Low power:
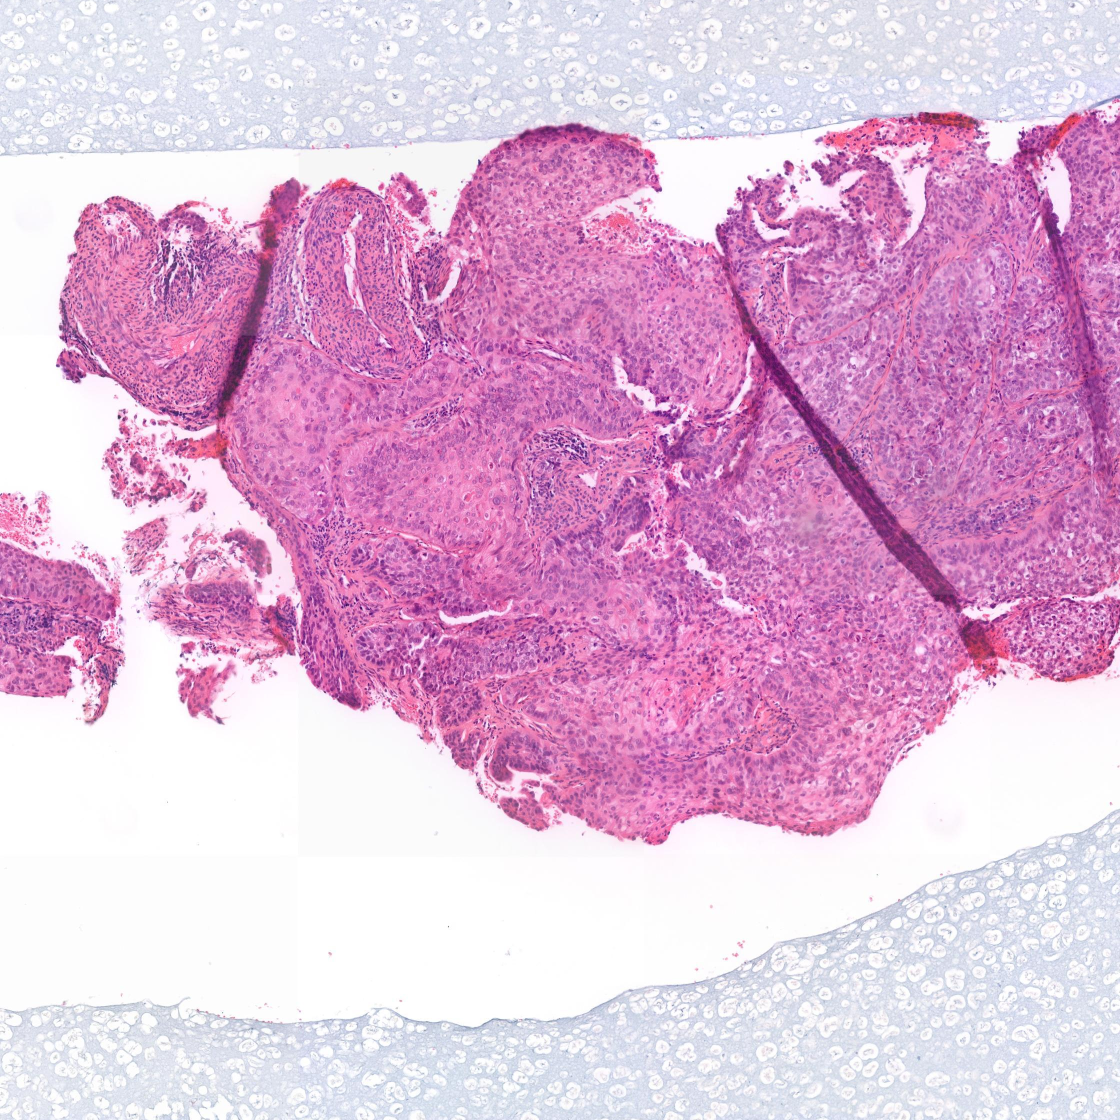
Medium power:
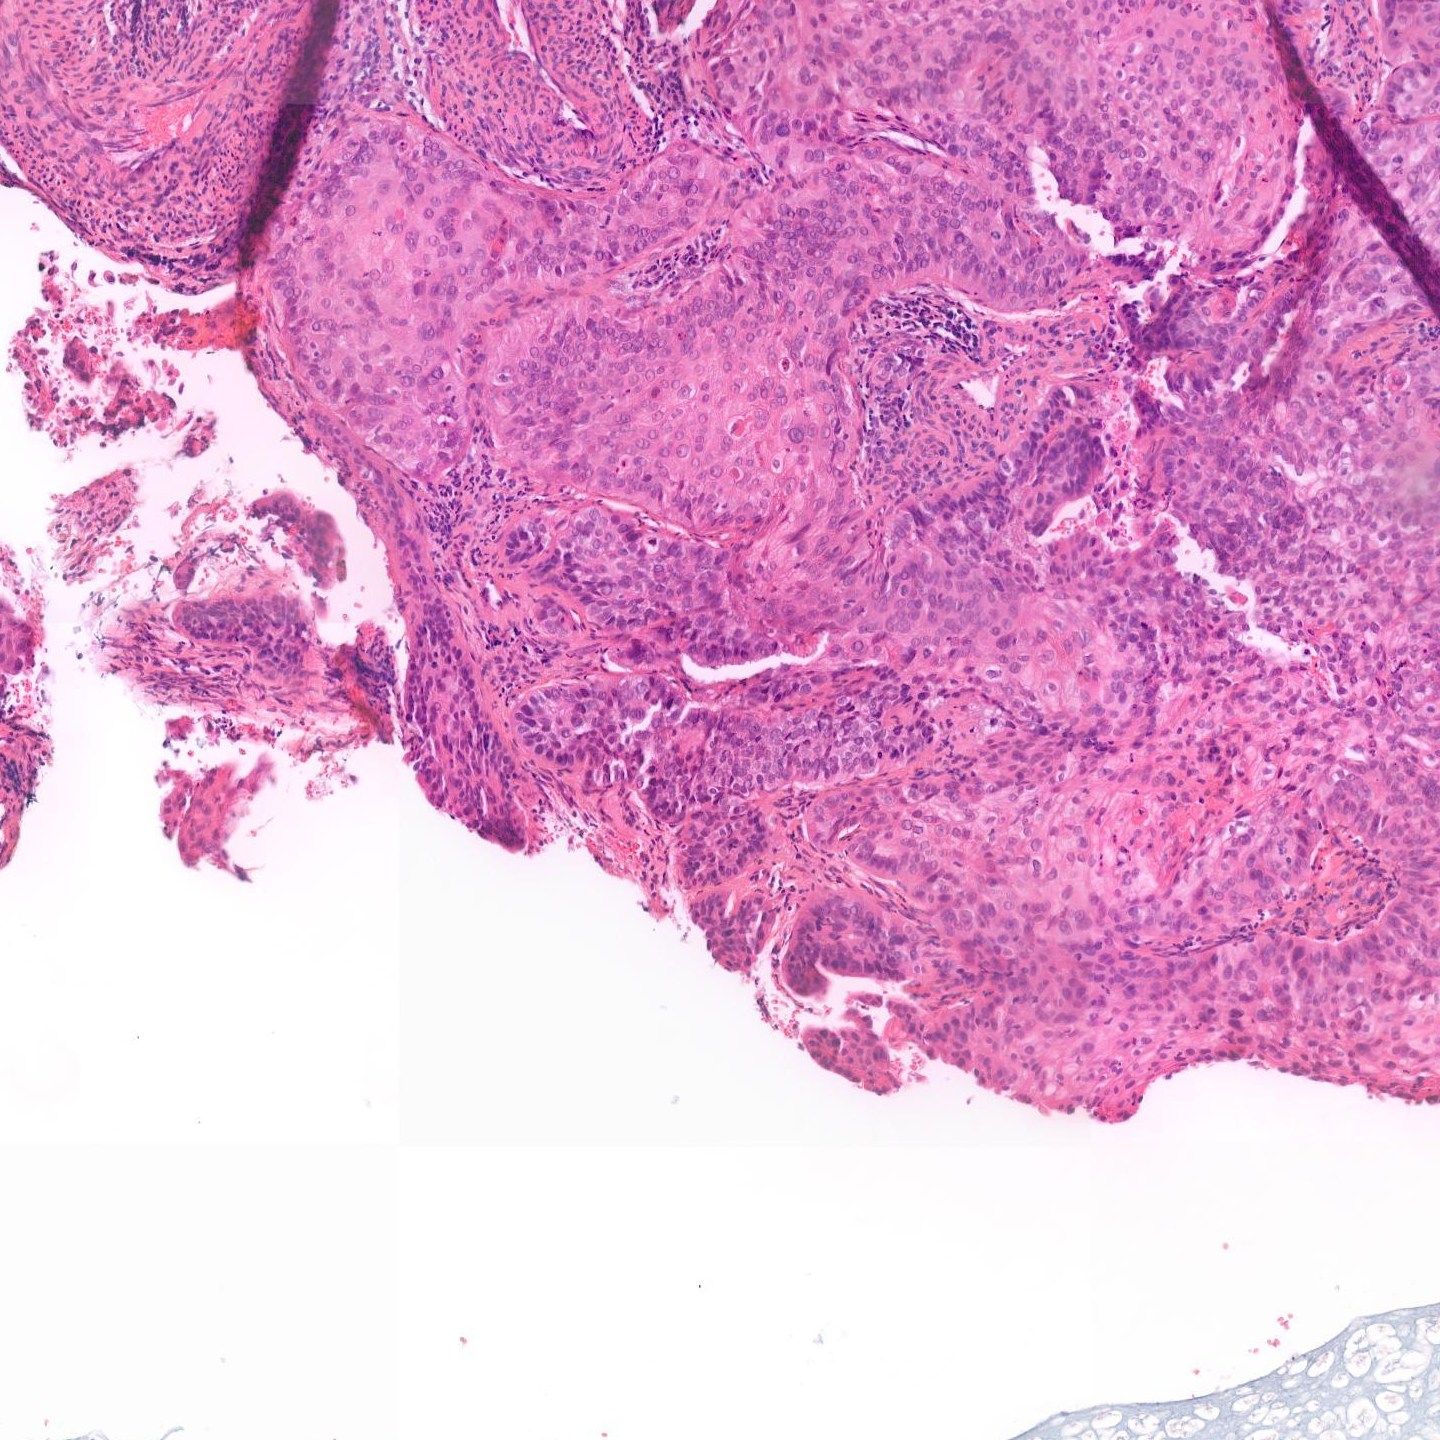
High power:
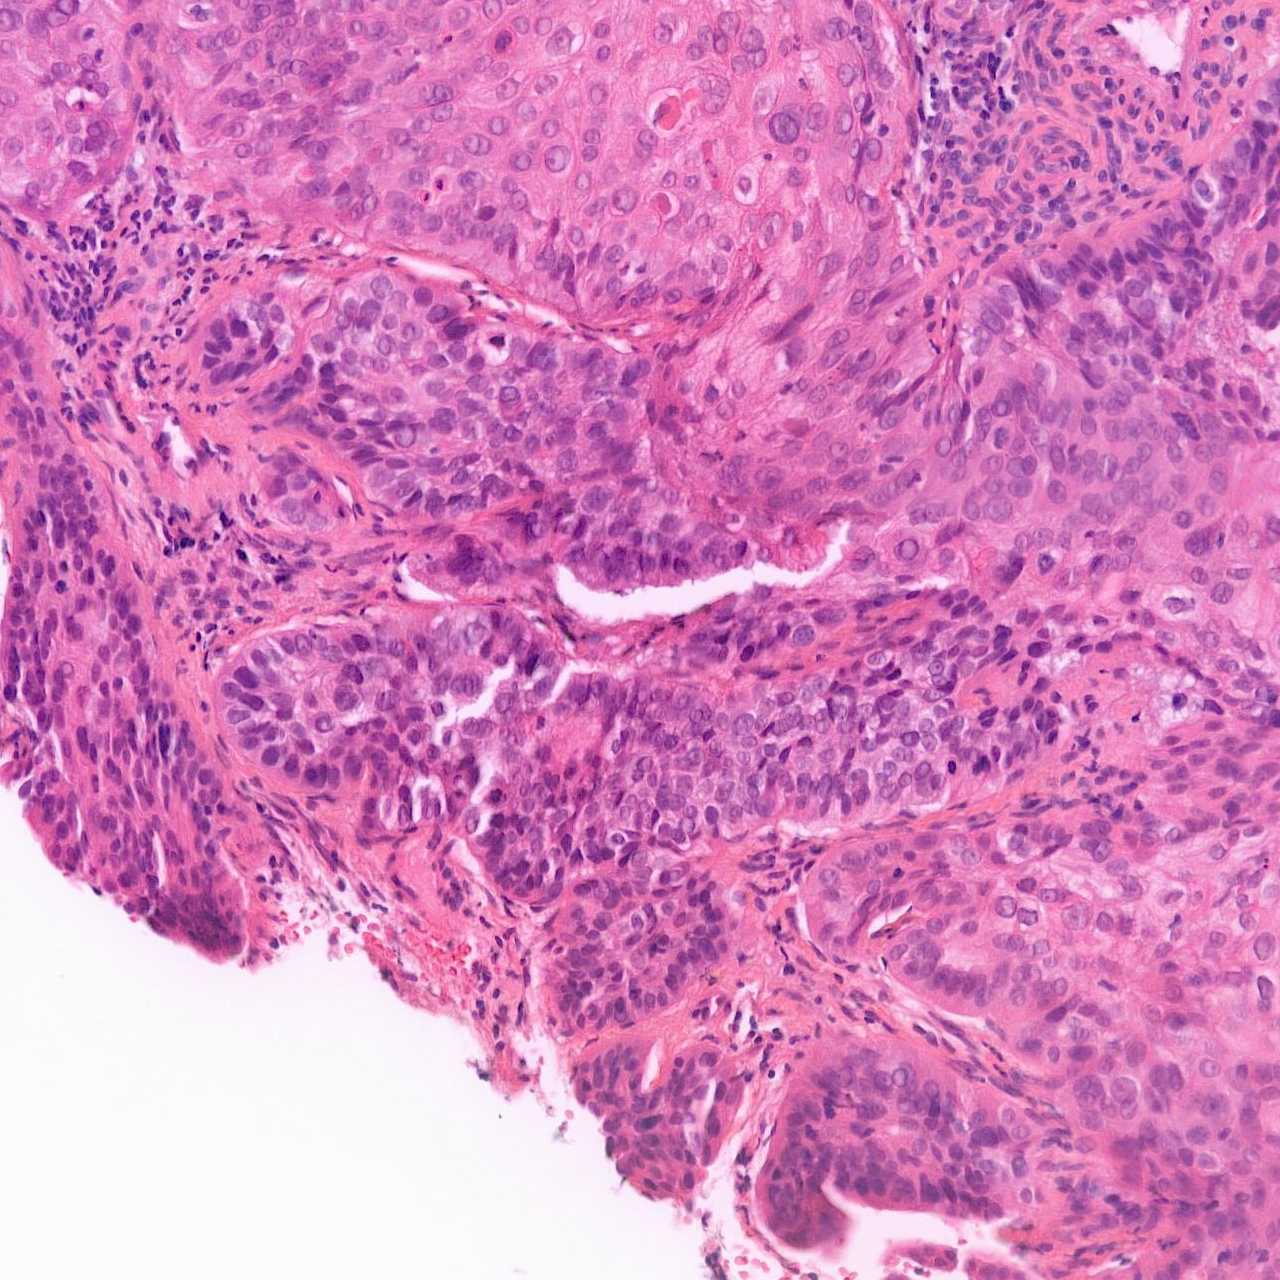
Cervical biopsy.
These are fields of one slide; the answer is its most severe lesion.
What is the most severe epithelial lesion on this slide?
Slide grade: invasive cancer (squamous carcinoma).